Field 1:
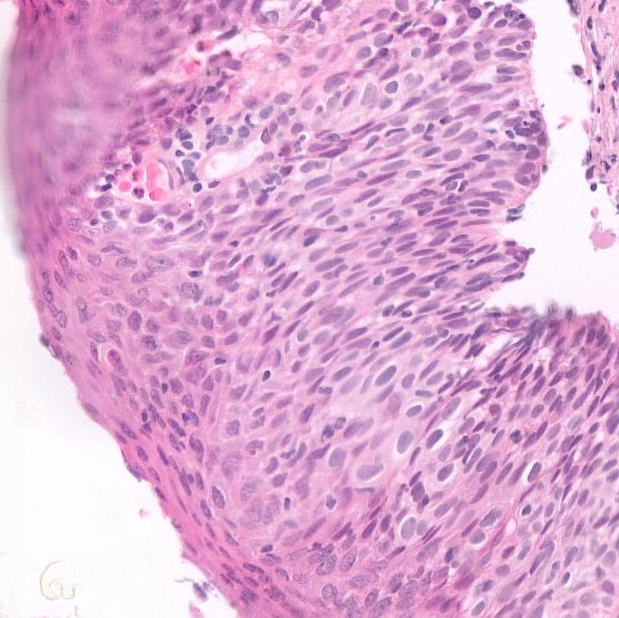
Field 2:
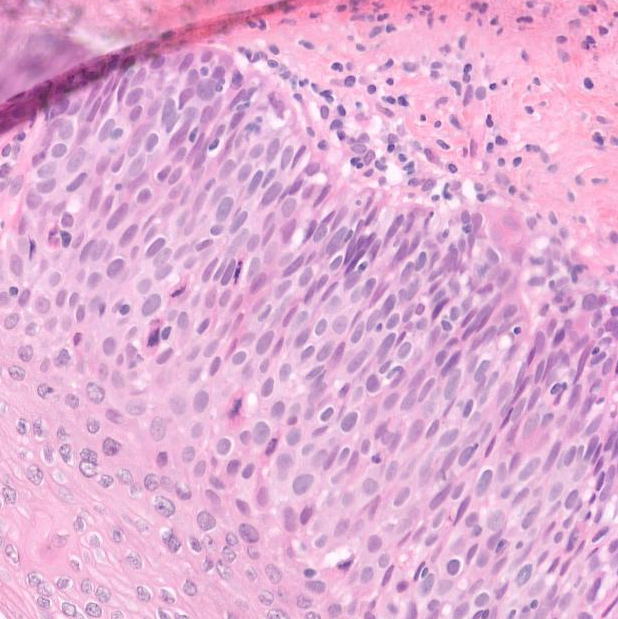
Cervical biopsy.
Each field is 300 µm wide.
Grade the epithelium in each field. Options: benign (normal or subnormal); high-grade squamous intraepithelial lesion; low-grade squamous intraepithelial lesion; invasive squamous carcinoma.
Field 1: high-grade squamous intraepithelial lesion.
Field 2: high-grade squamous intraepithelial lesion.